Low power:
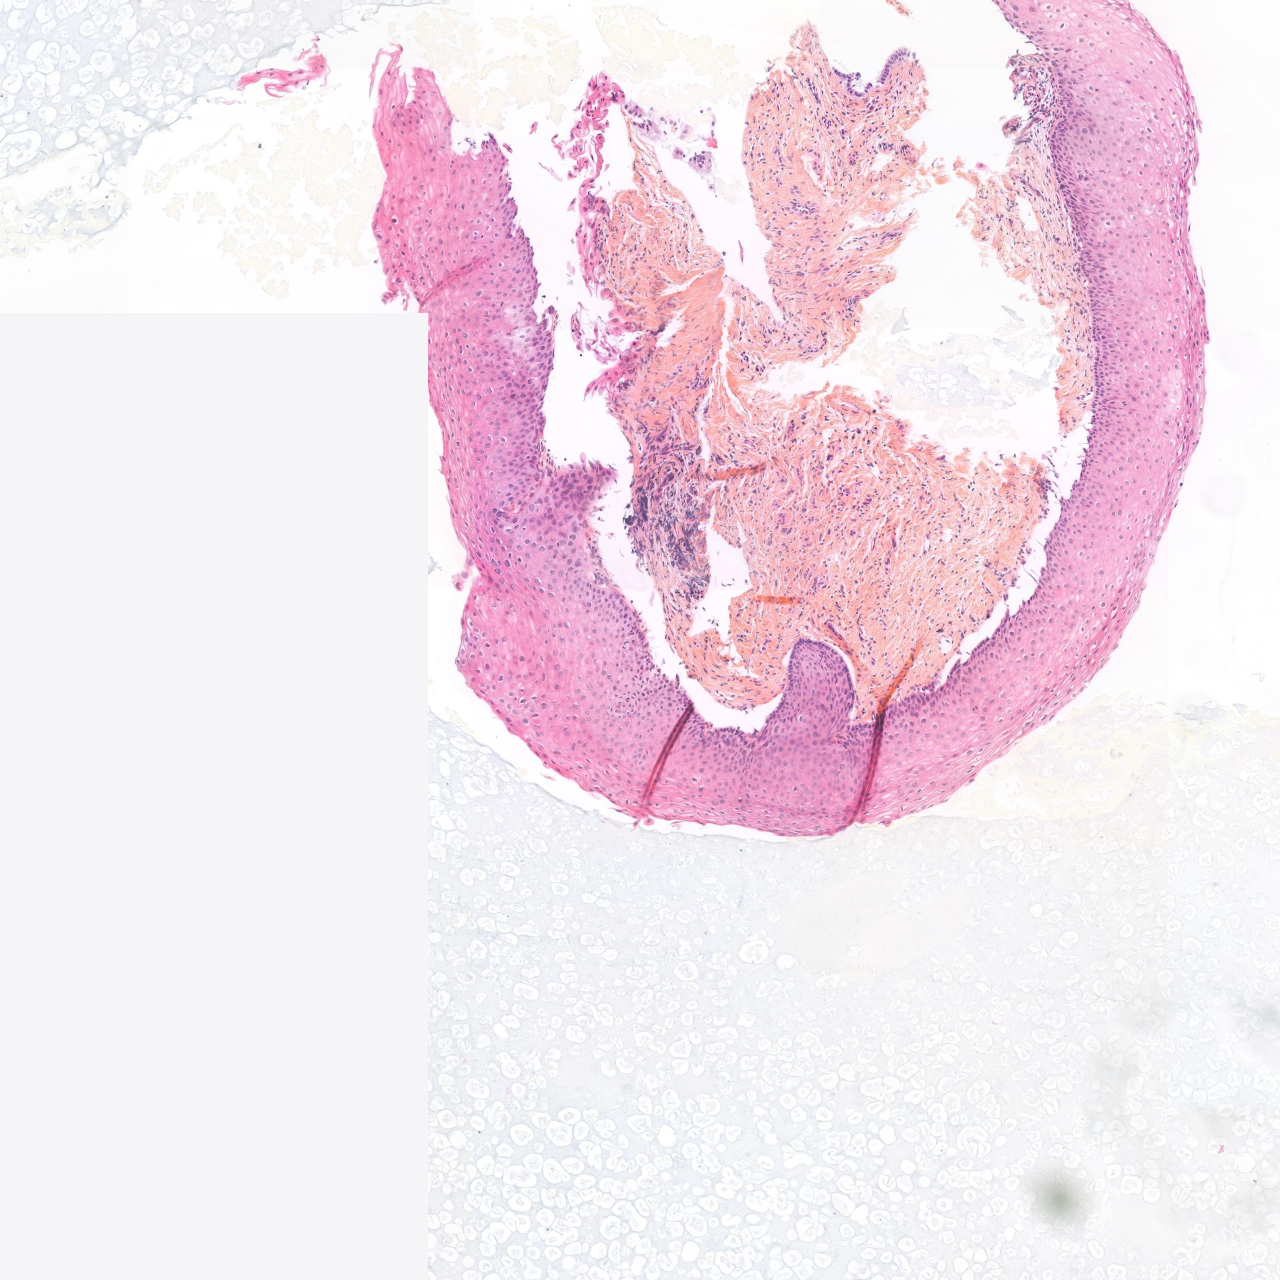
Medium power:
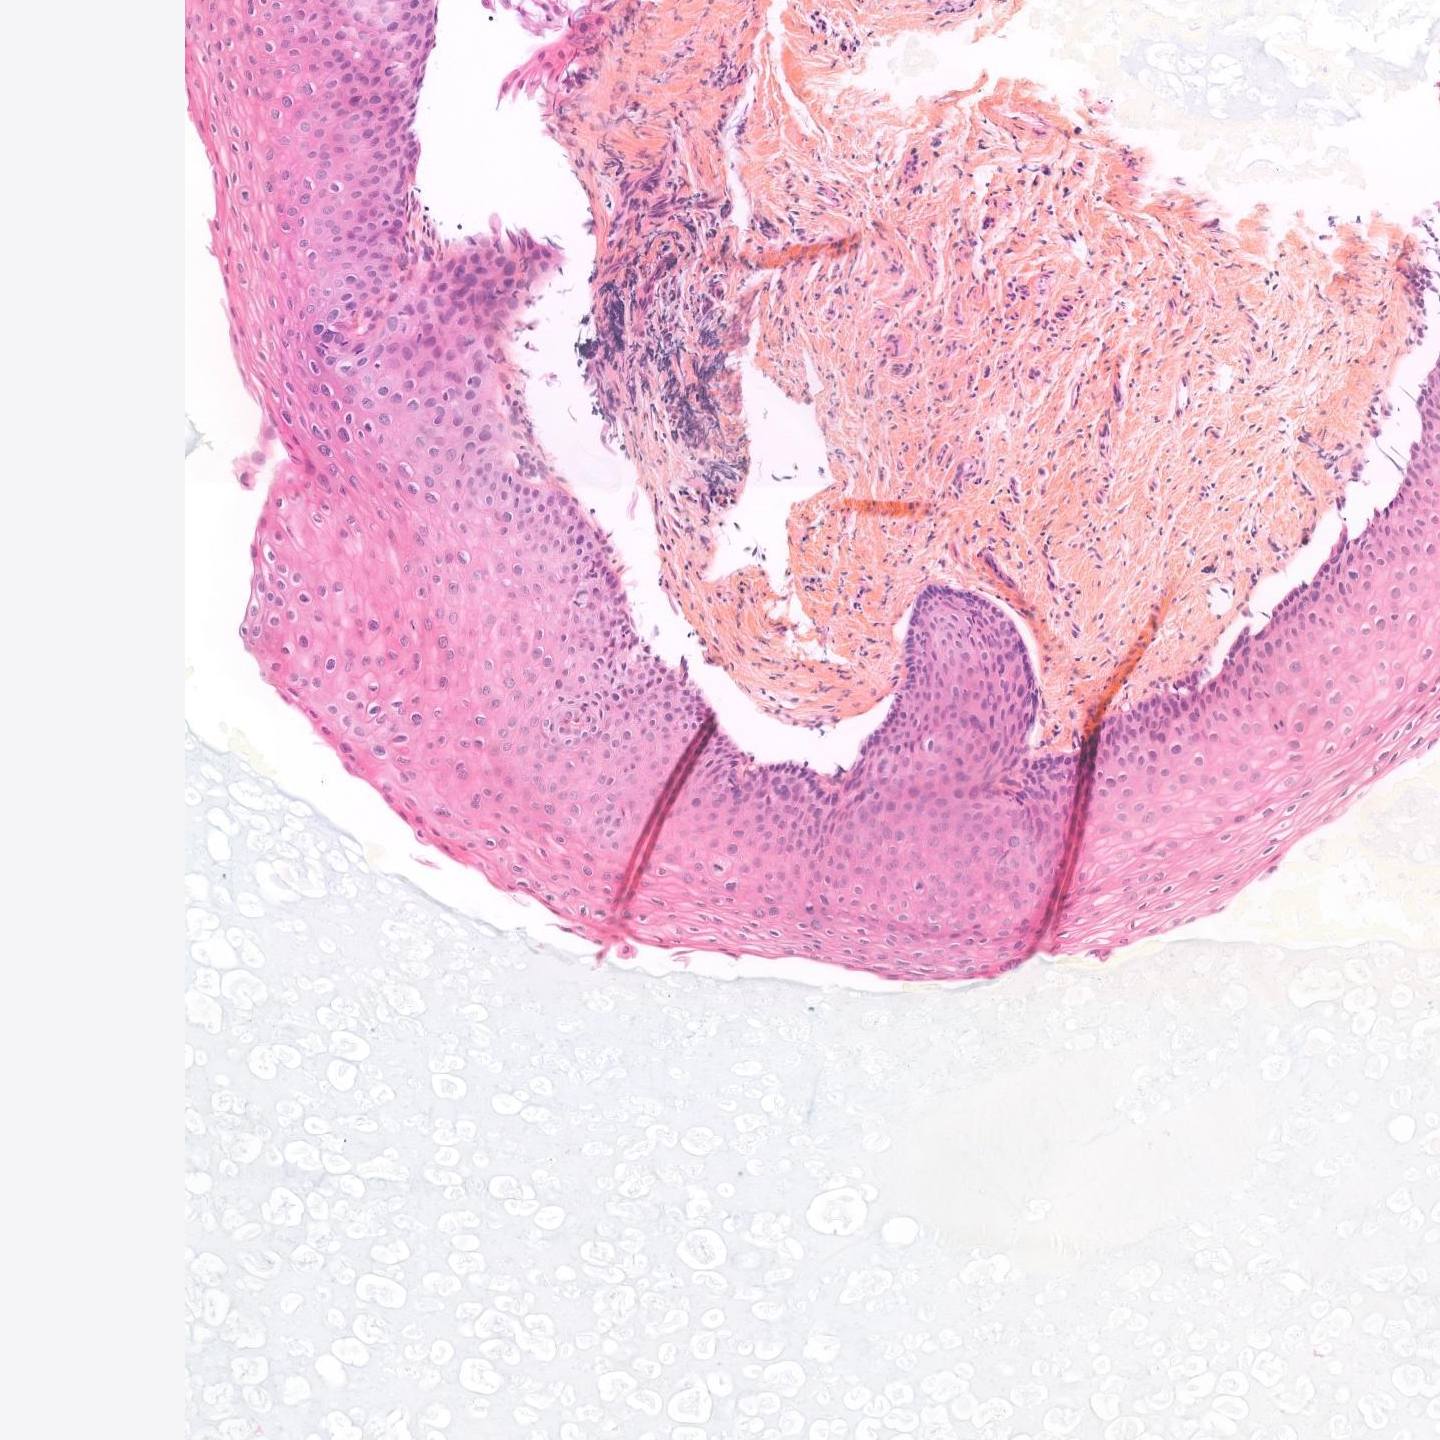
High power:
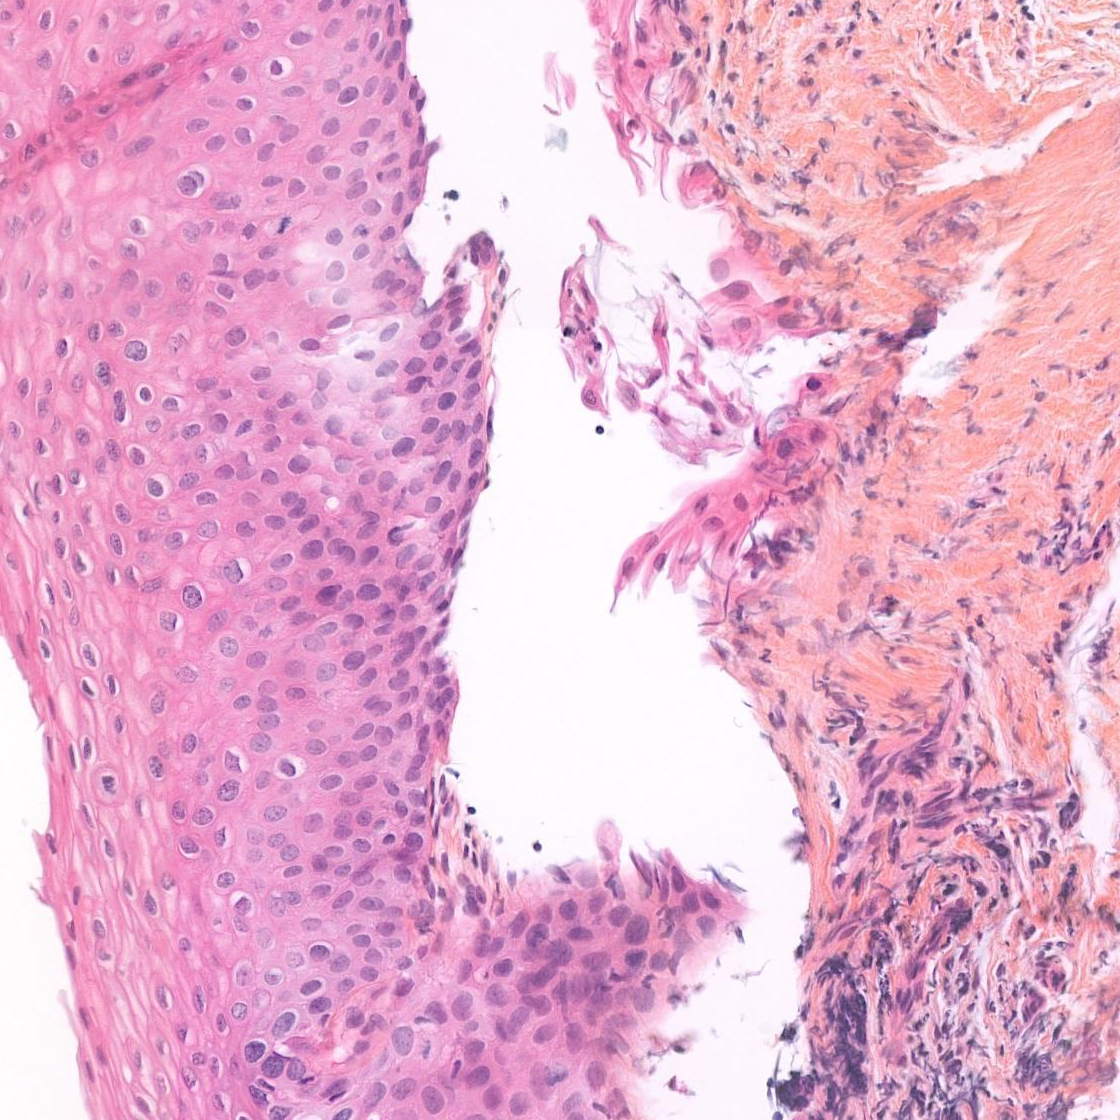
Biopsy of the uterine cervix.
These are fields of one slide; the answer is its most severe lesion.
LSIL (low-grade squamous intraepithelial lesion).